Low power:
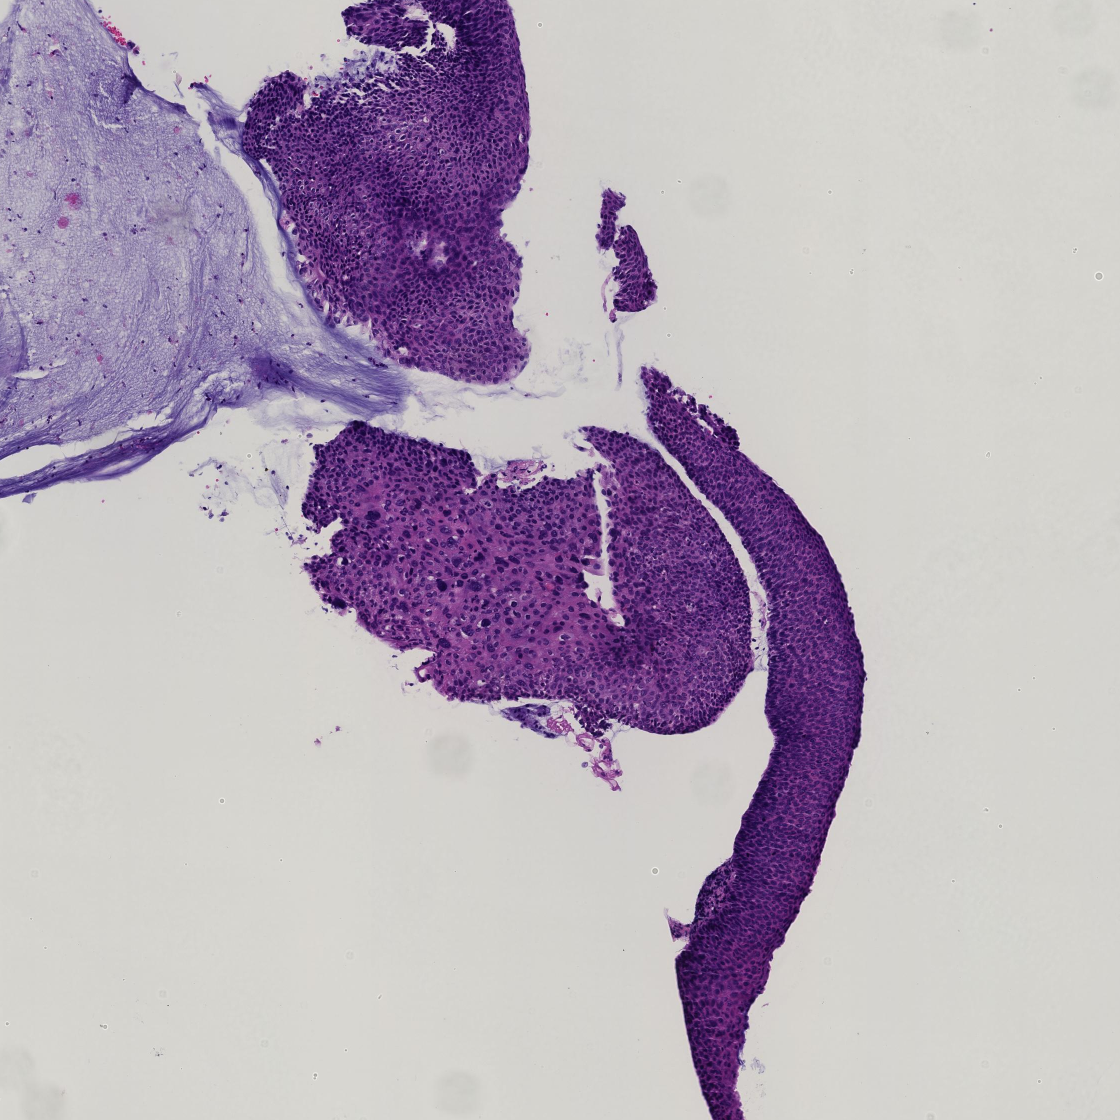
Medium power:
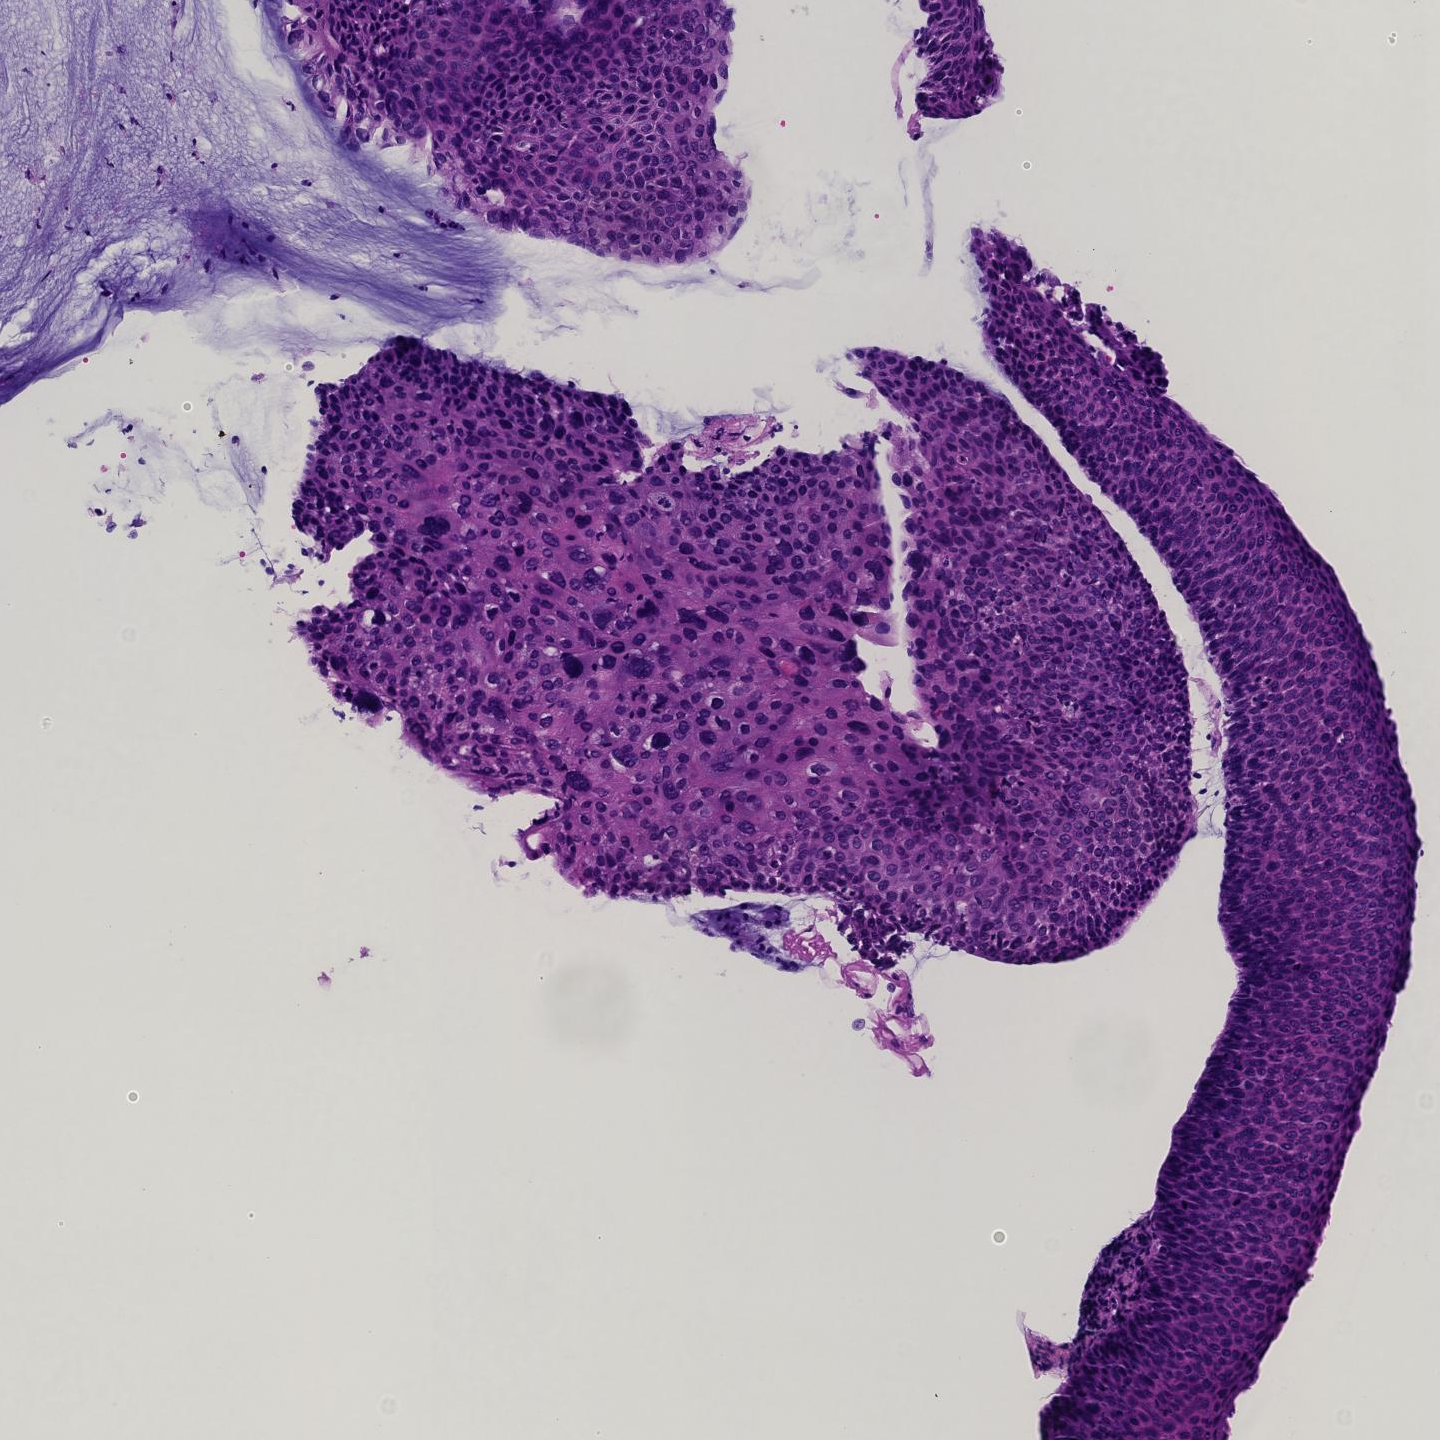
Cervical biopsy.
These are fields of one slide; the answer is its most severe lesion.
Slide grade: high-grade squamous intraepithelial lesion.